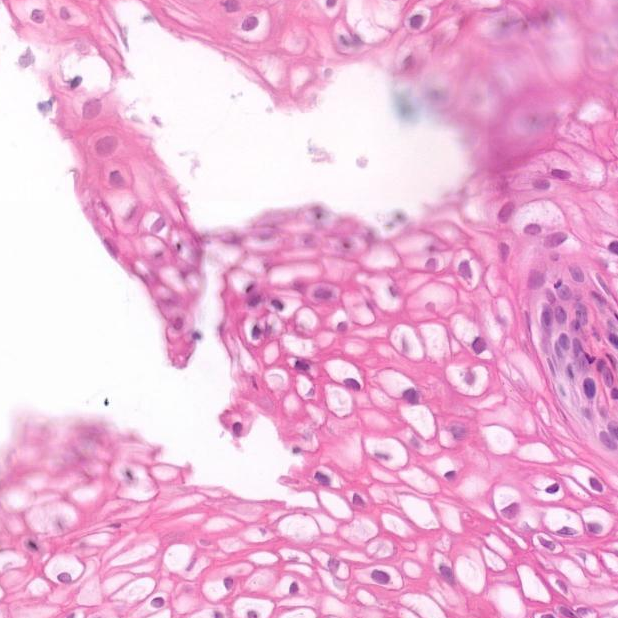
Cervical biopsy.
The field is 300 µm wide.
Low-grade squamous intraepithelial lesion.